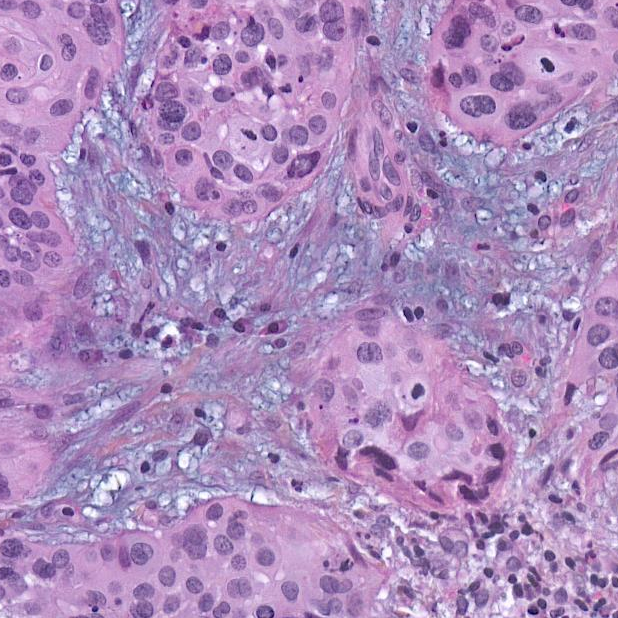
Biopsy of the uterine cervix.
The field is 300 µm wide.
Invasive squamous carcinoma.